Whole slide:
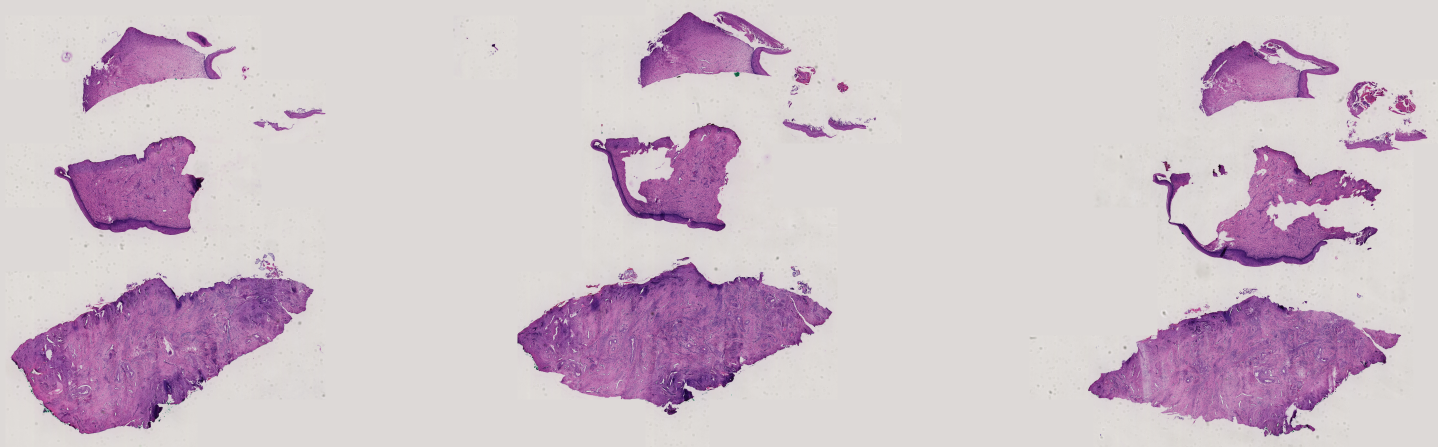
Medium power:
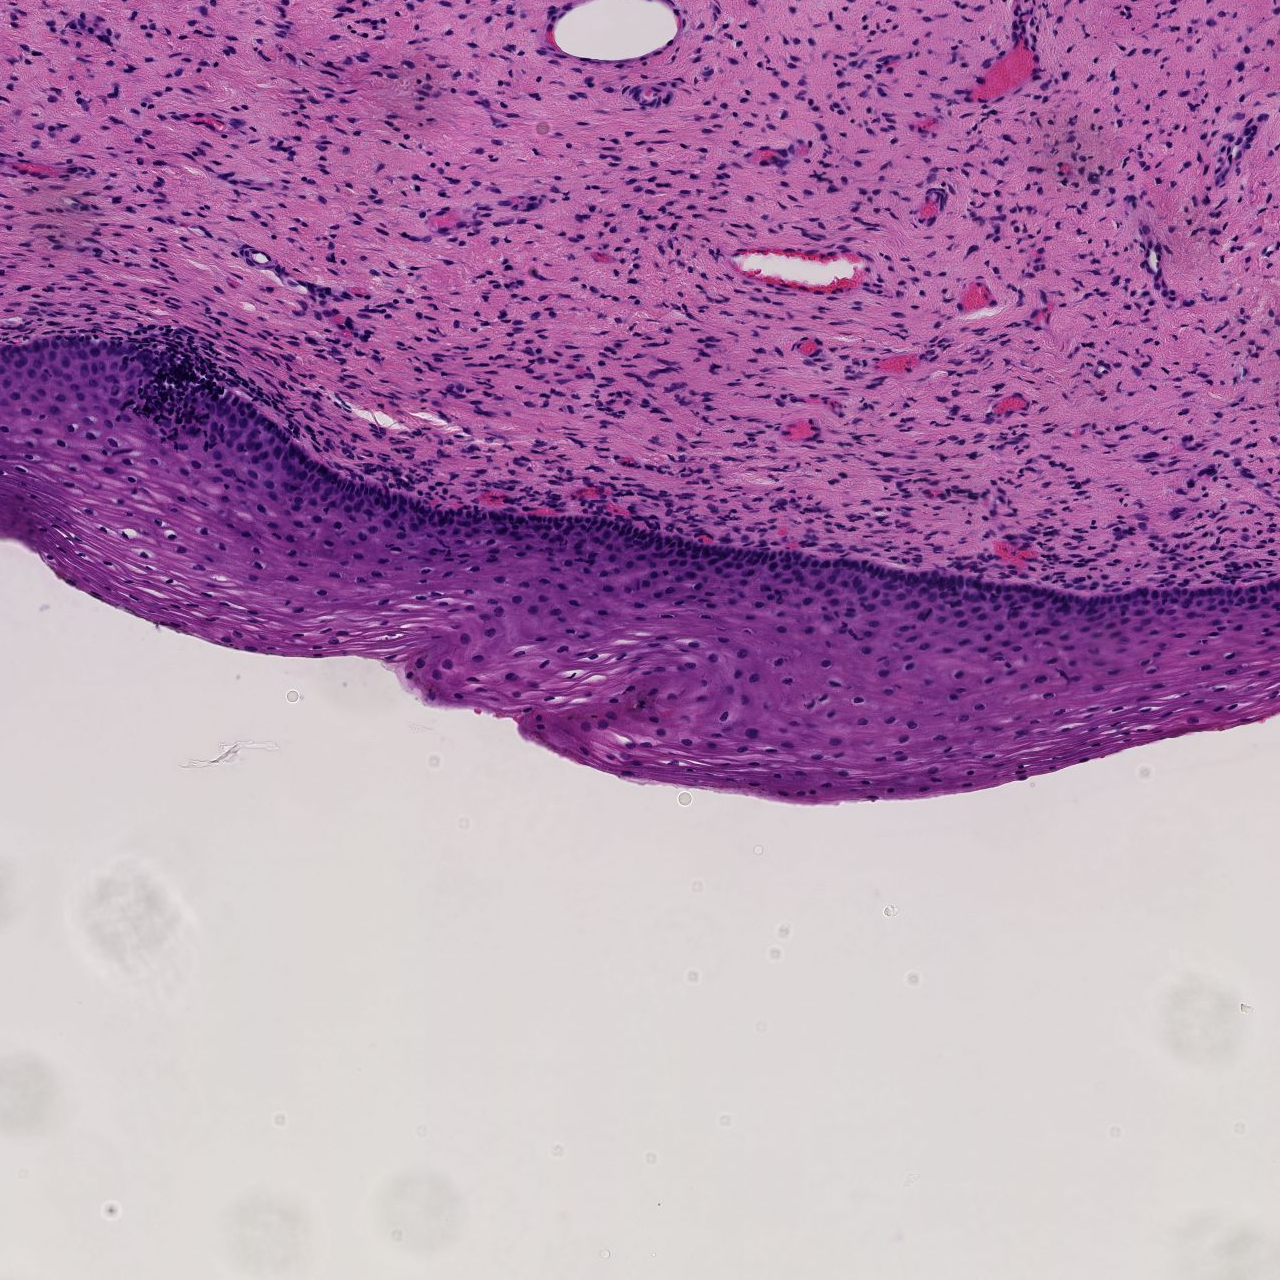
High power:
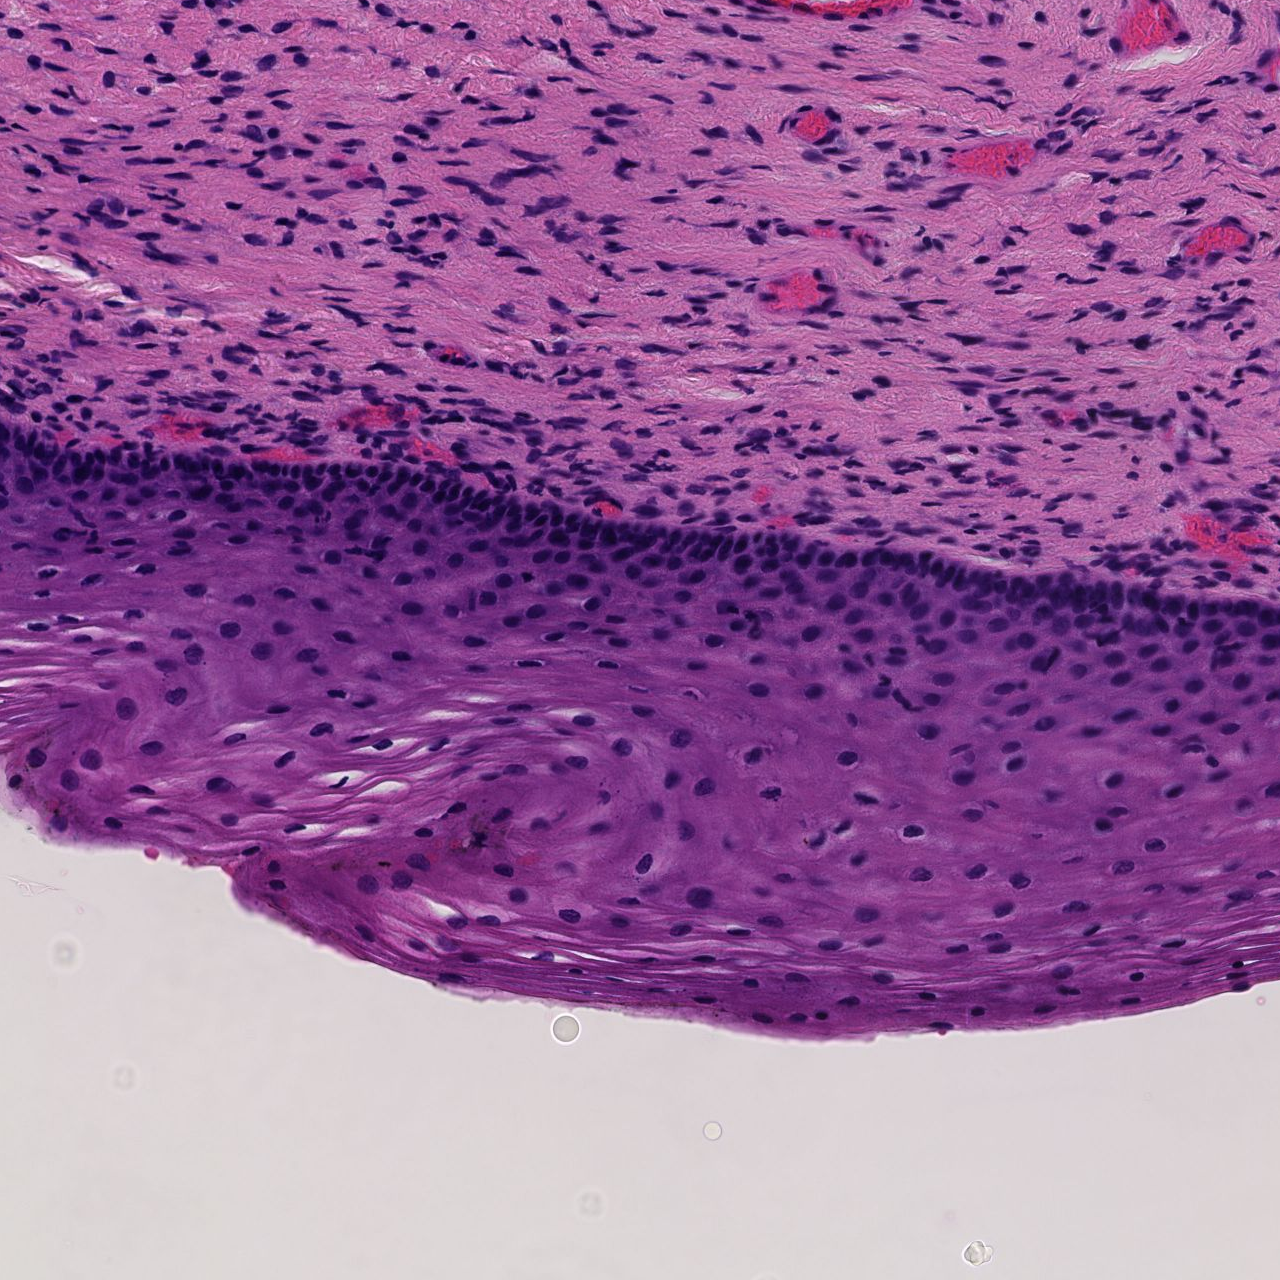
Cervical conization.
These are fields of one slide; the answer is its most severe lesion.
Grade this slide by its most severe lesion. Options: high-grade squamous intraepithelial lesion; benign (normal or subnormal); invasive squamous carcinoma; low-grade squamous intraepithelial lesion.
Benign (normal or subnormal).